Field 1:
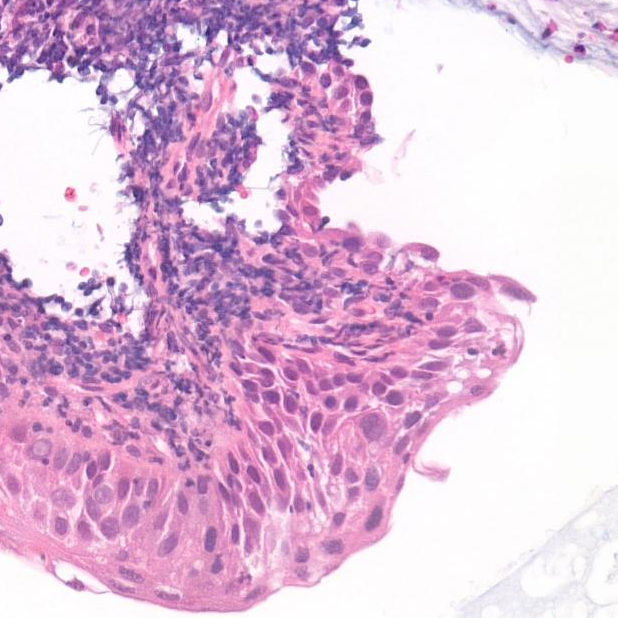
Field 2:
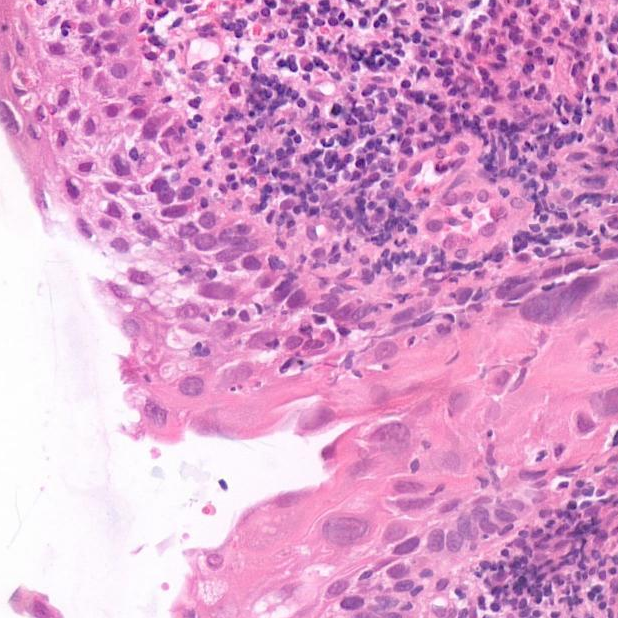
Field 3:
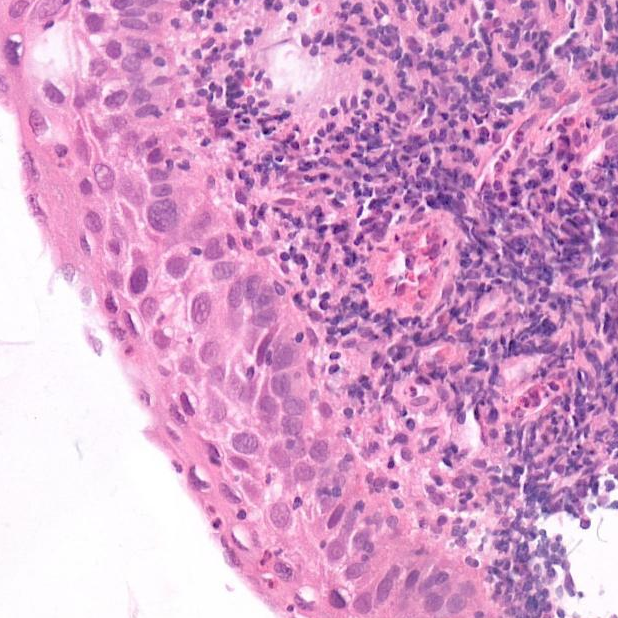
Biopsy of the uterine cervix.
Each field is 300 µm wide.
Field 1: low-grade squamous intraepithelial lesion.
Field 2: low-grade squamous intraepithelial lesion.
Field 3: low-grade squamous intraepithelial lesion.